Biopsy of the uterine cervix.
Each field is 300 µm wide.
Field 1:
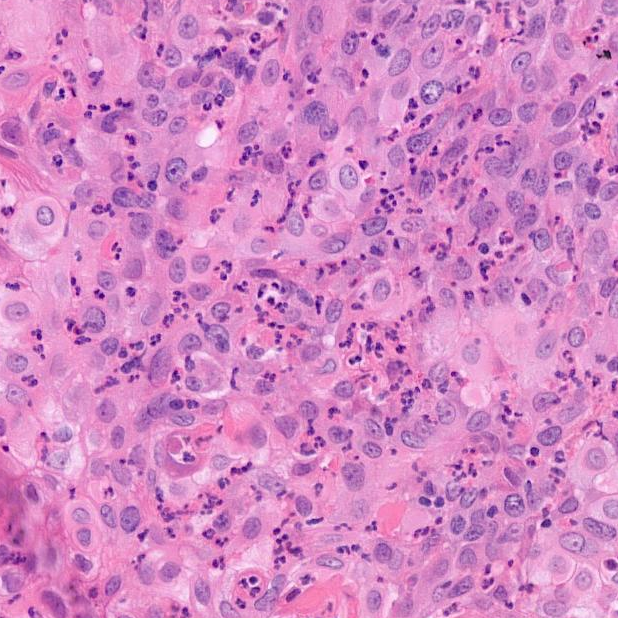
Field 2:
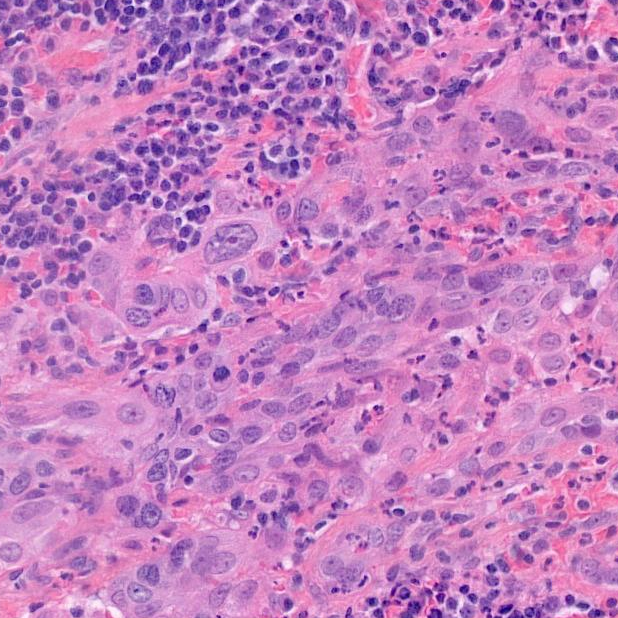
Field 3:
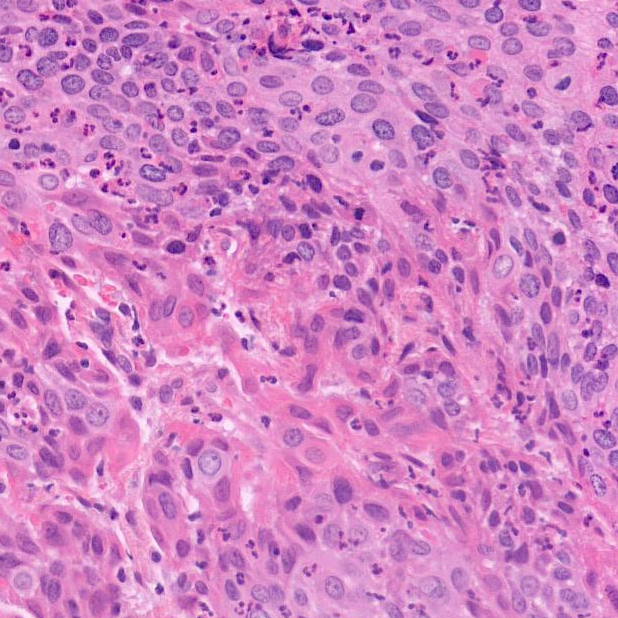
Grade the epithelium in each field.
Field 1: invasive cancer (squamous carcinoma).
Field 2: invasive cancer (squamous carcinoma).
Field 3: invasive cancer (squamous carcinoma).